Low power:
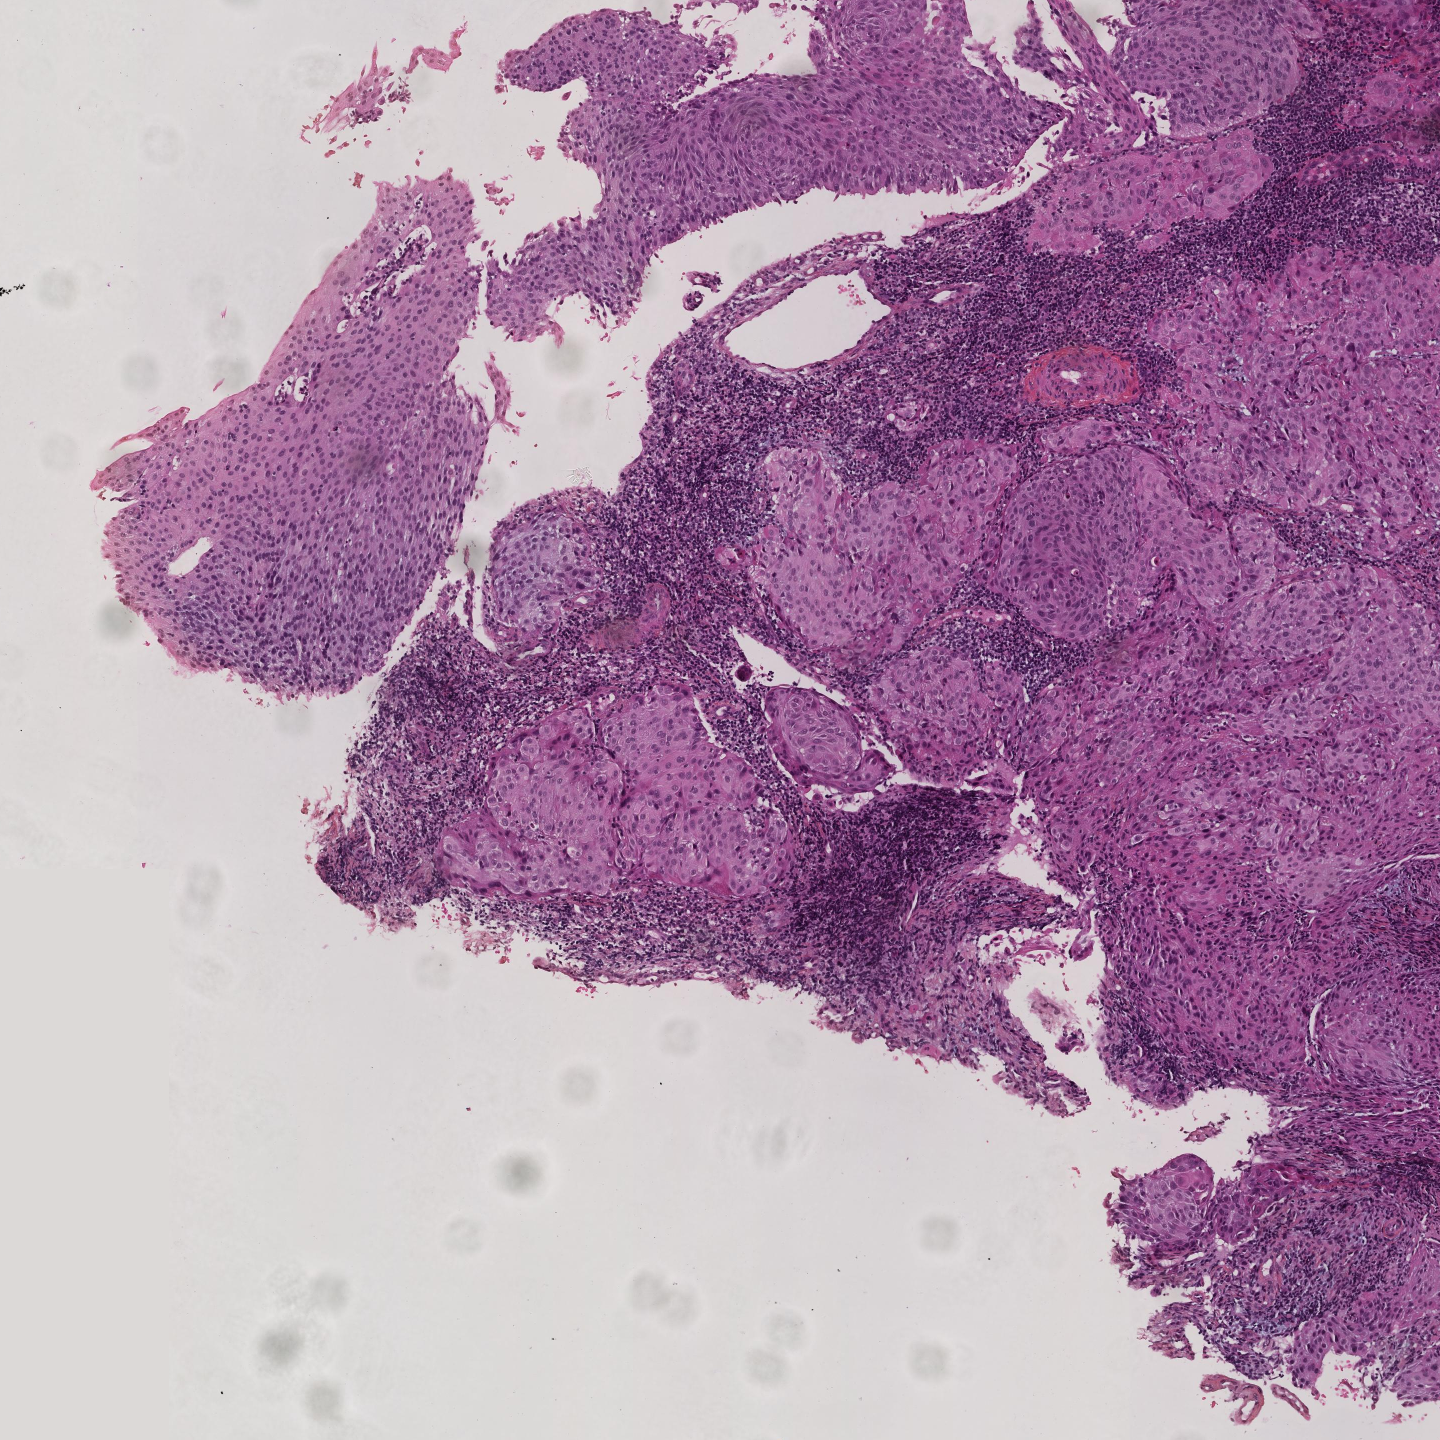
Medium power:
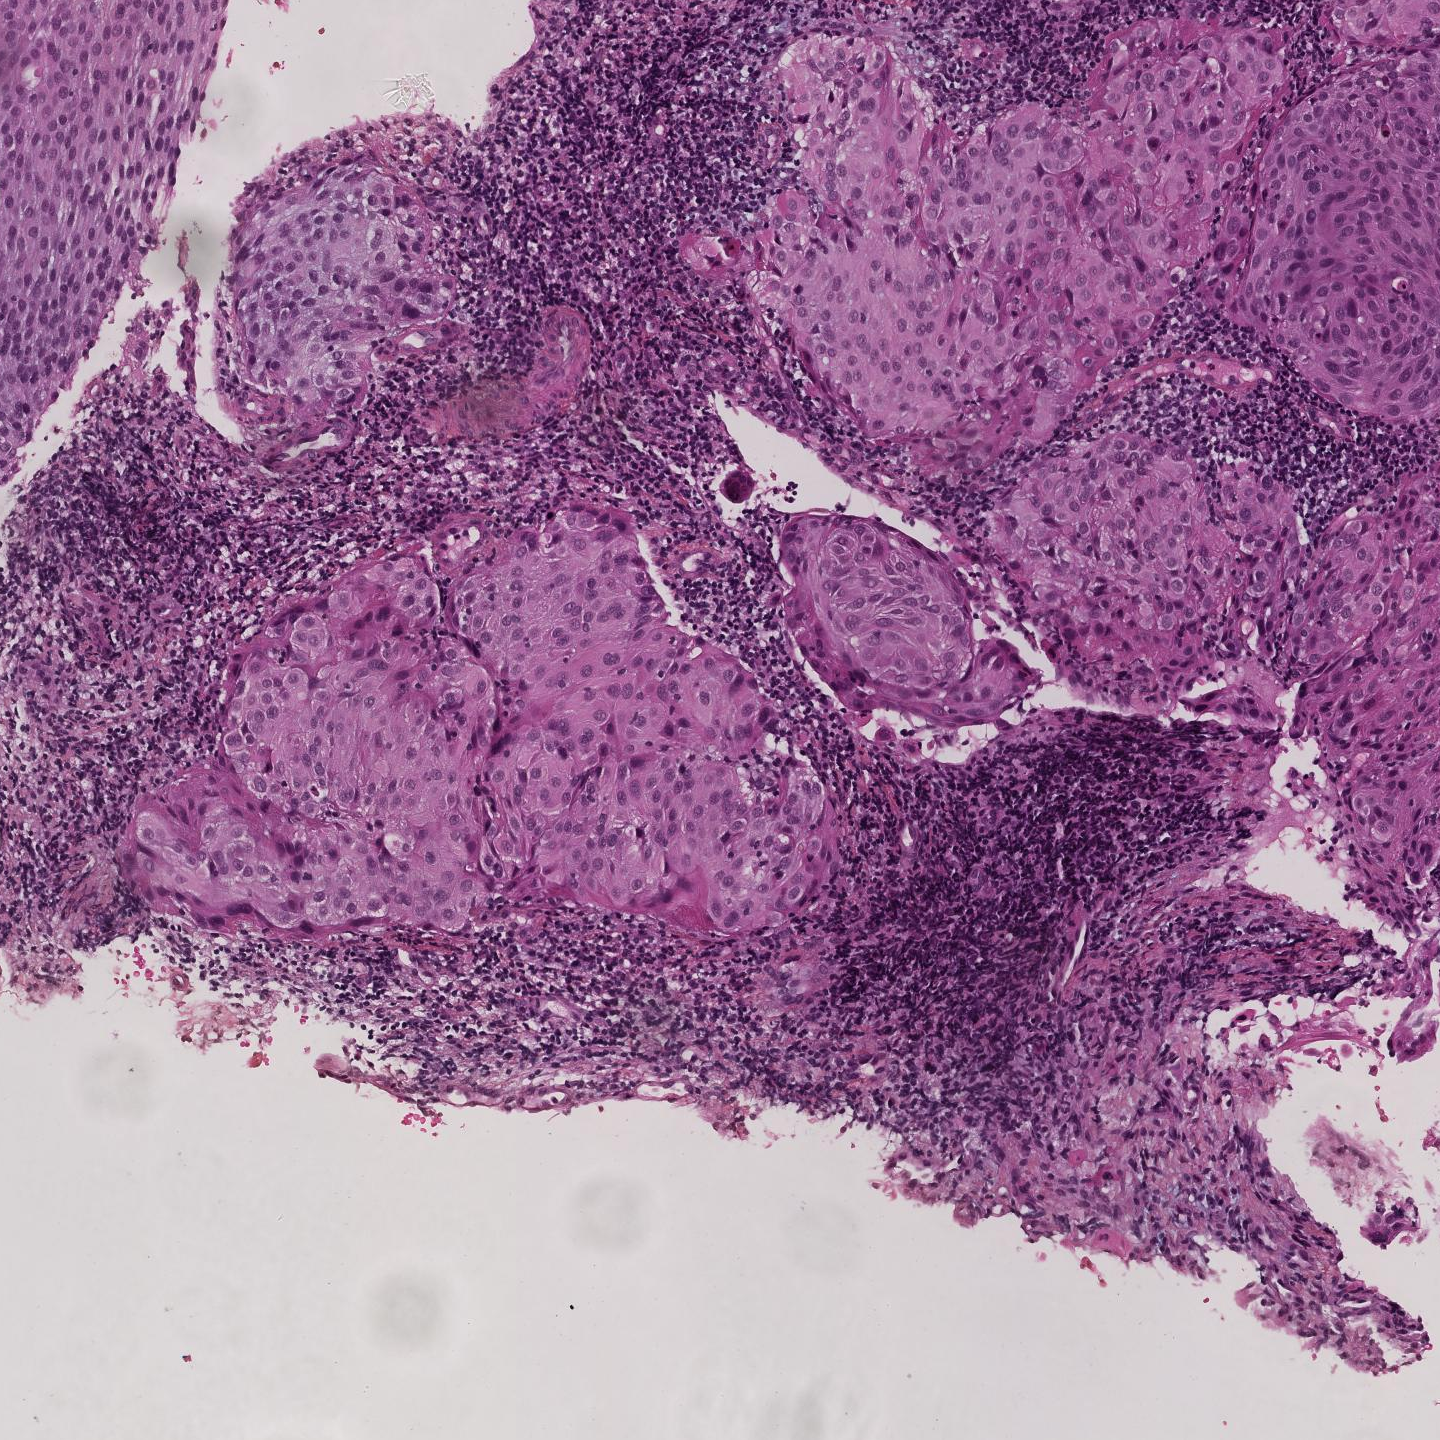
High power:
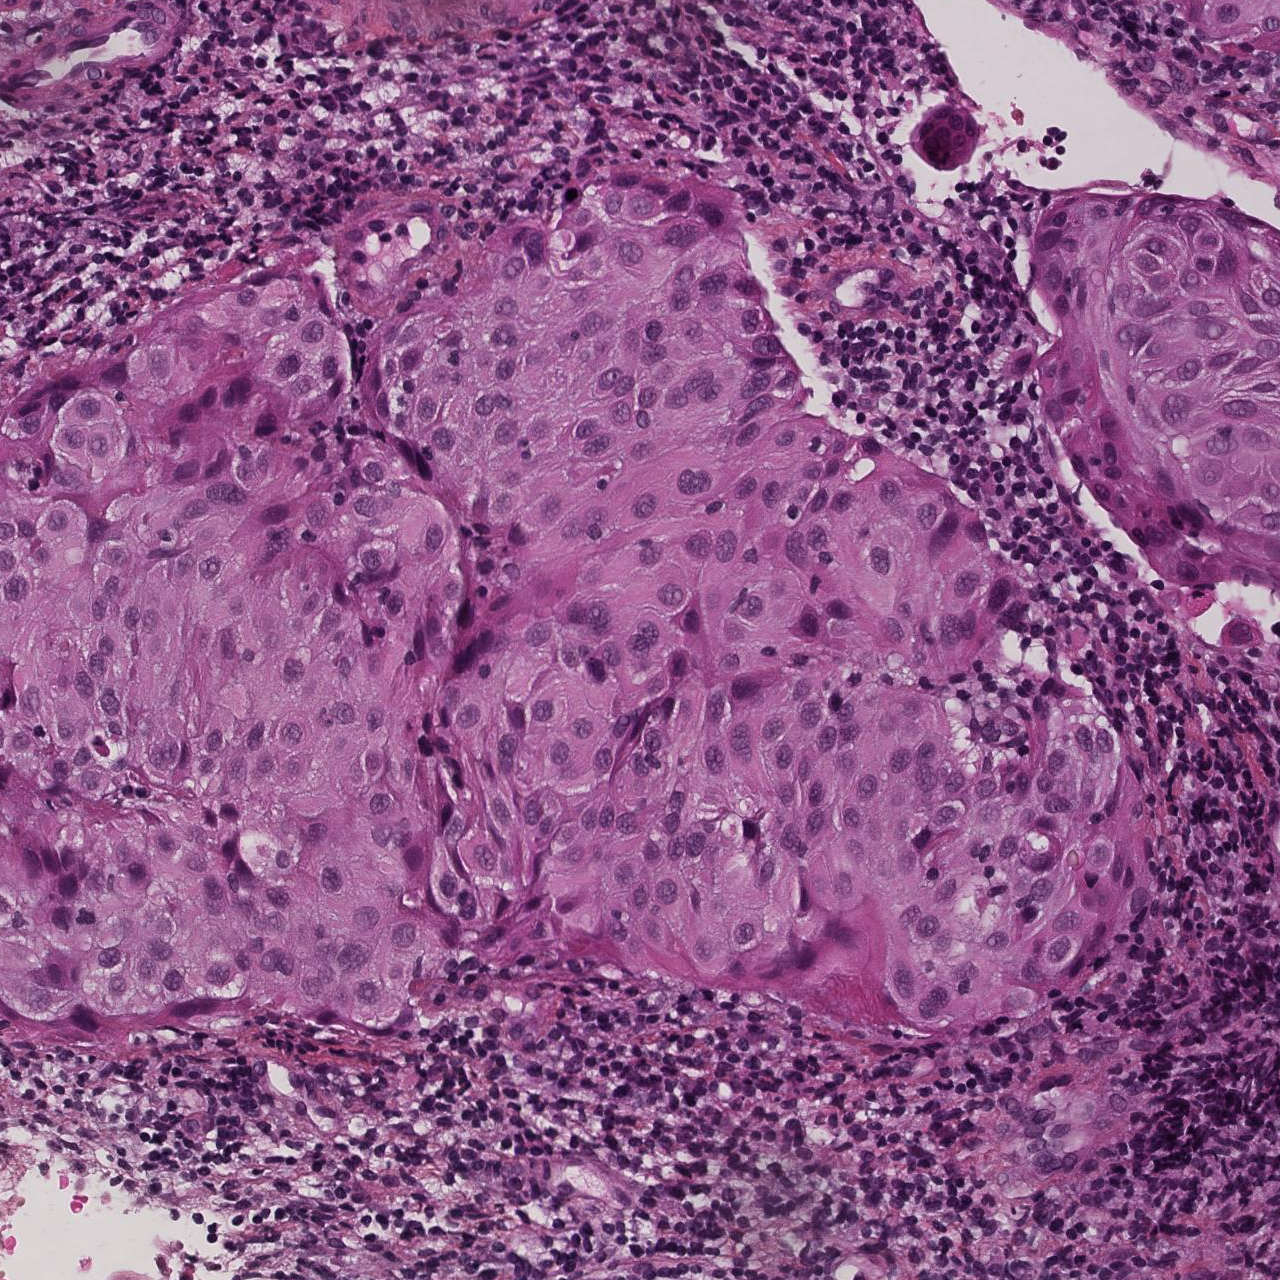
Cervical biopsy.
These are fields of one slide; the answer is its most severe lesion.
Invasive squamous carcinoma.